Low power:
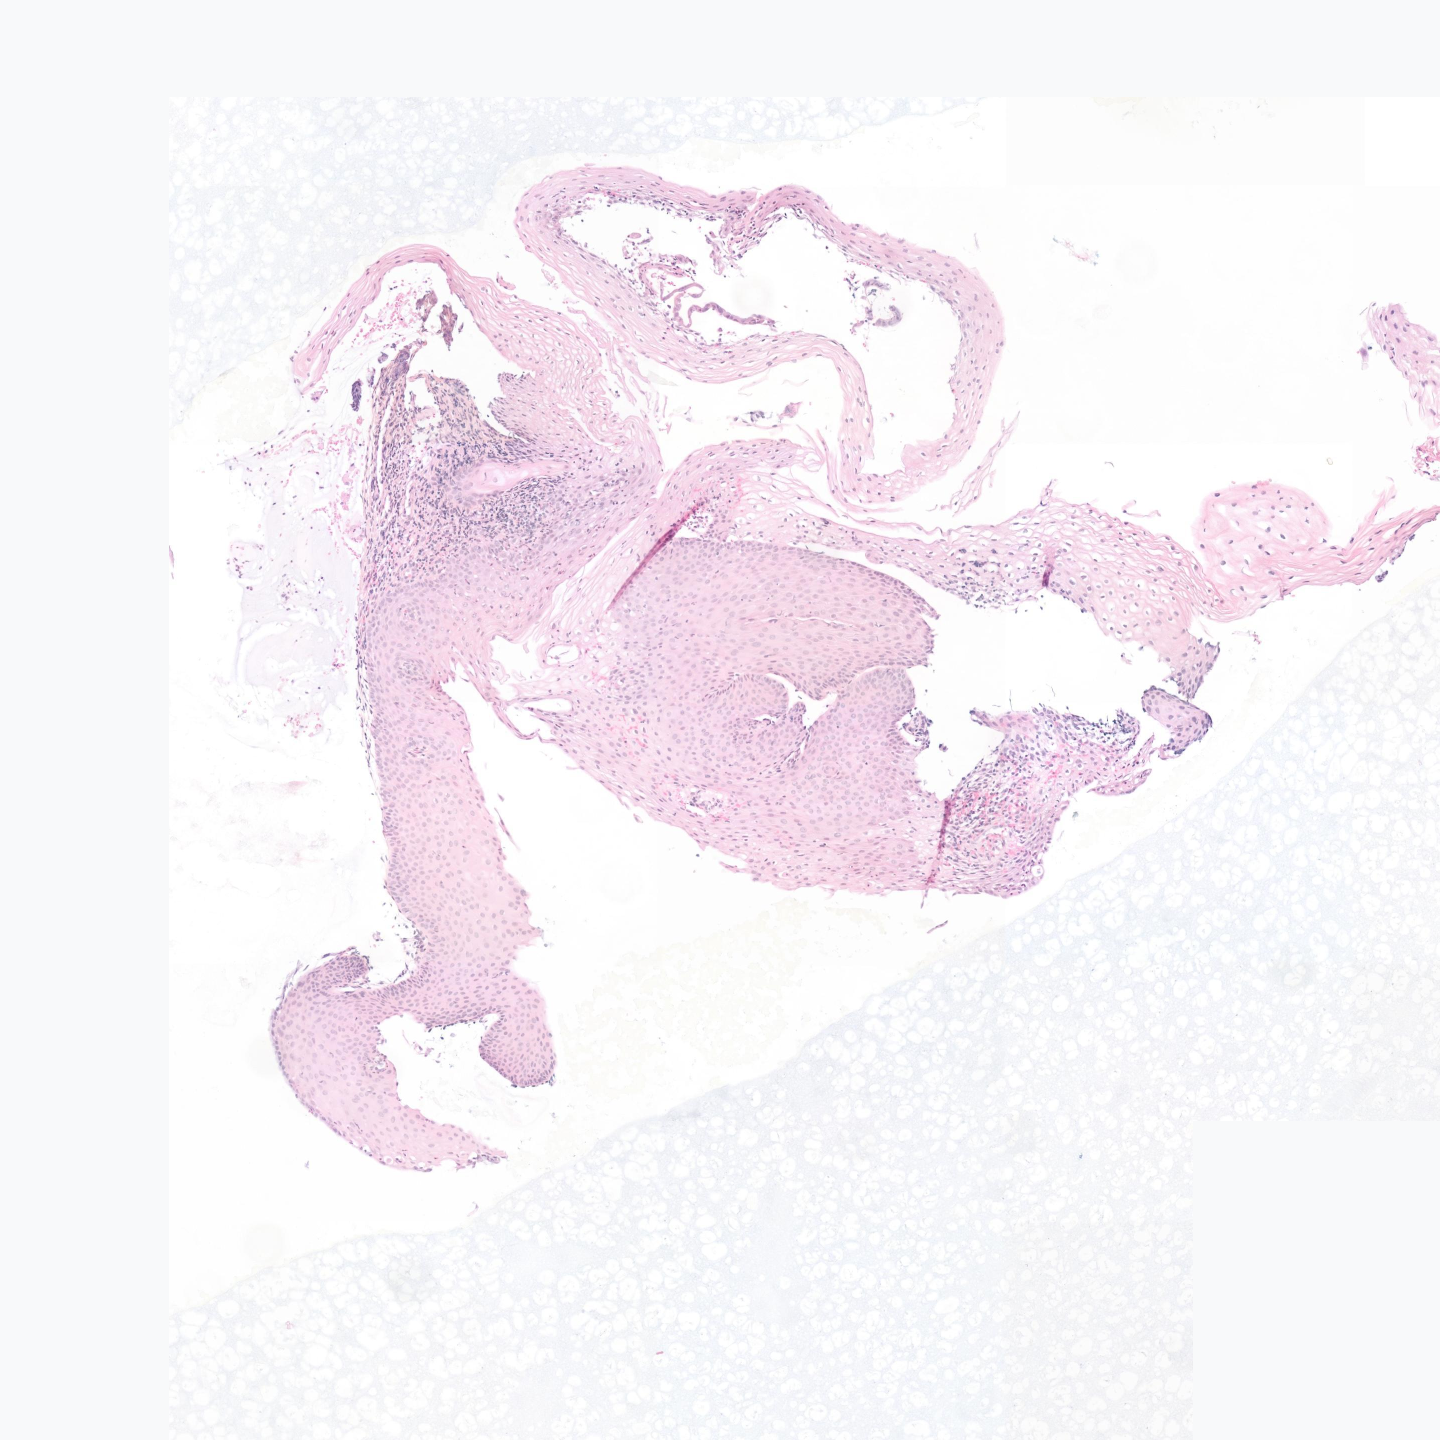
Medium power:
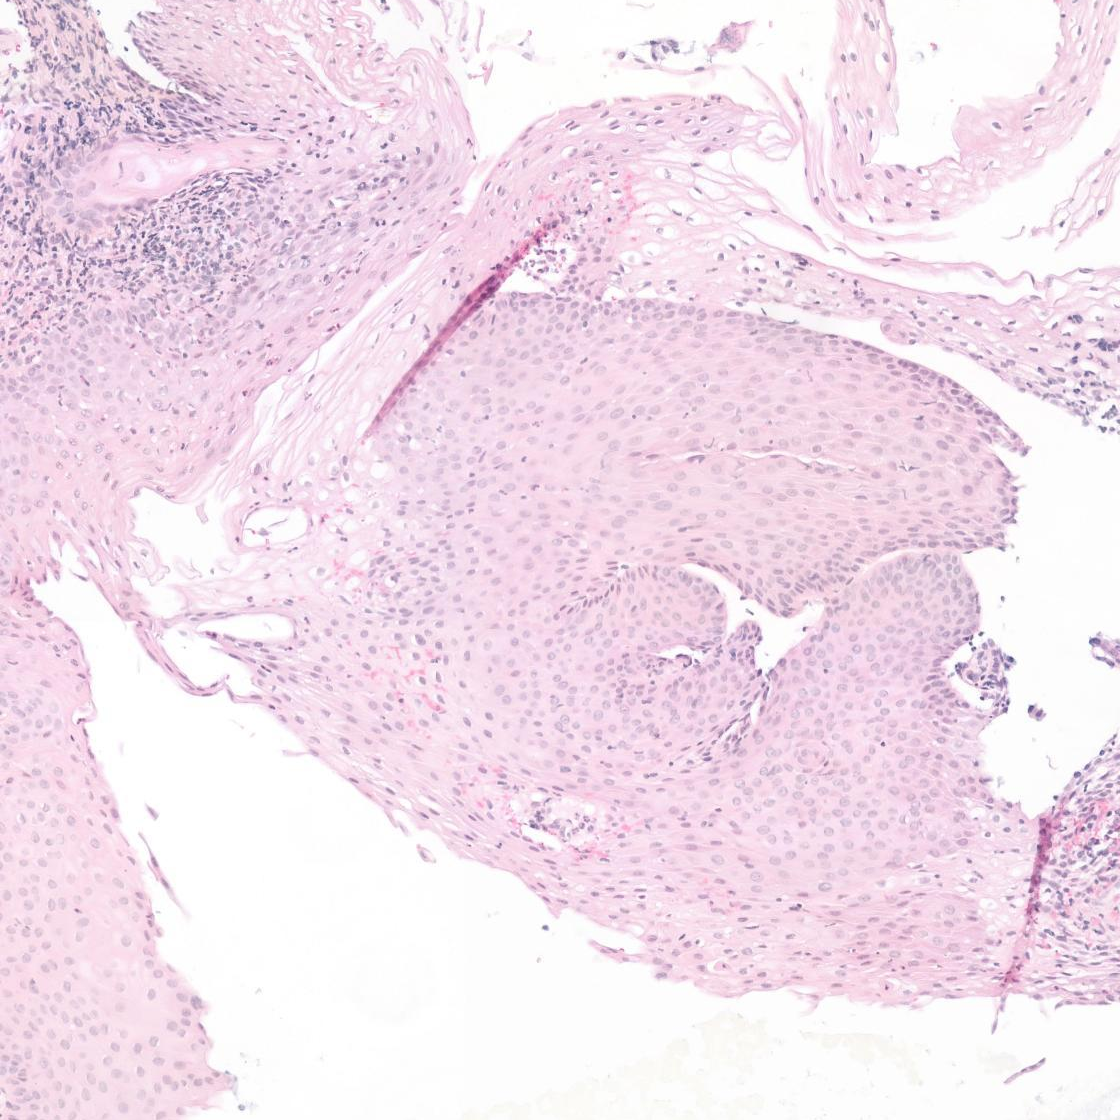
Cervical biopsy.
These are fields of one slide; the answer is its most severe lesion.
Most severe finding on the slide: benign.